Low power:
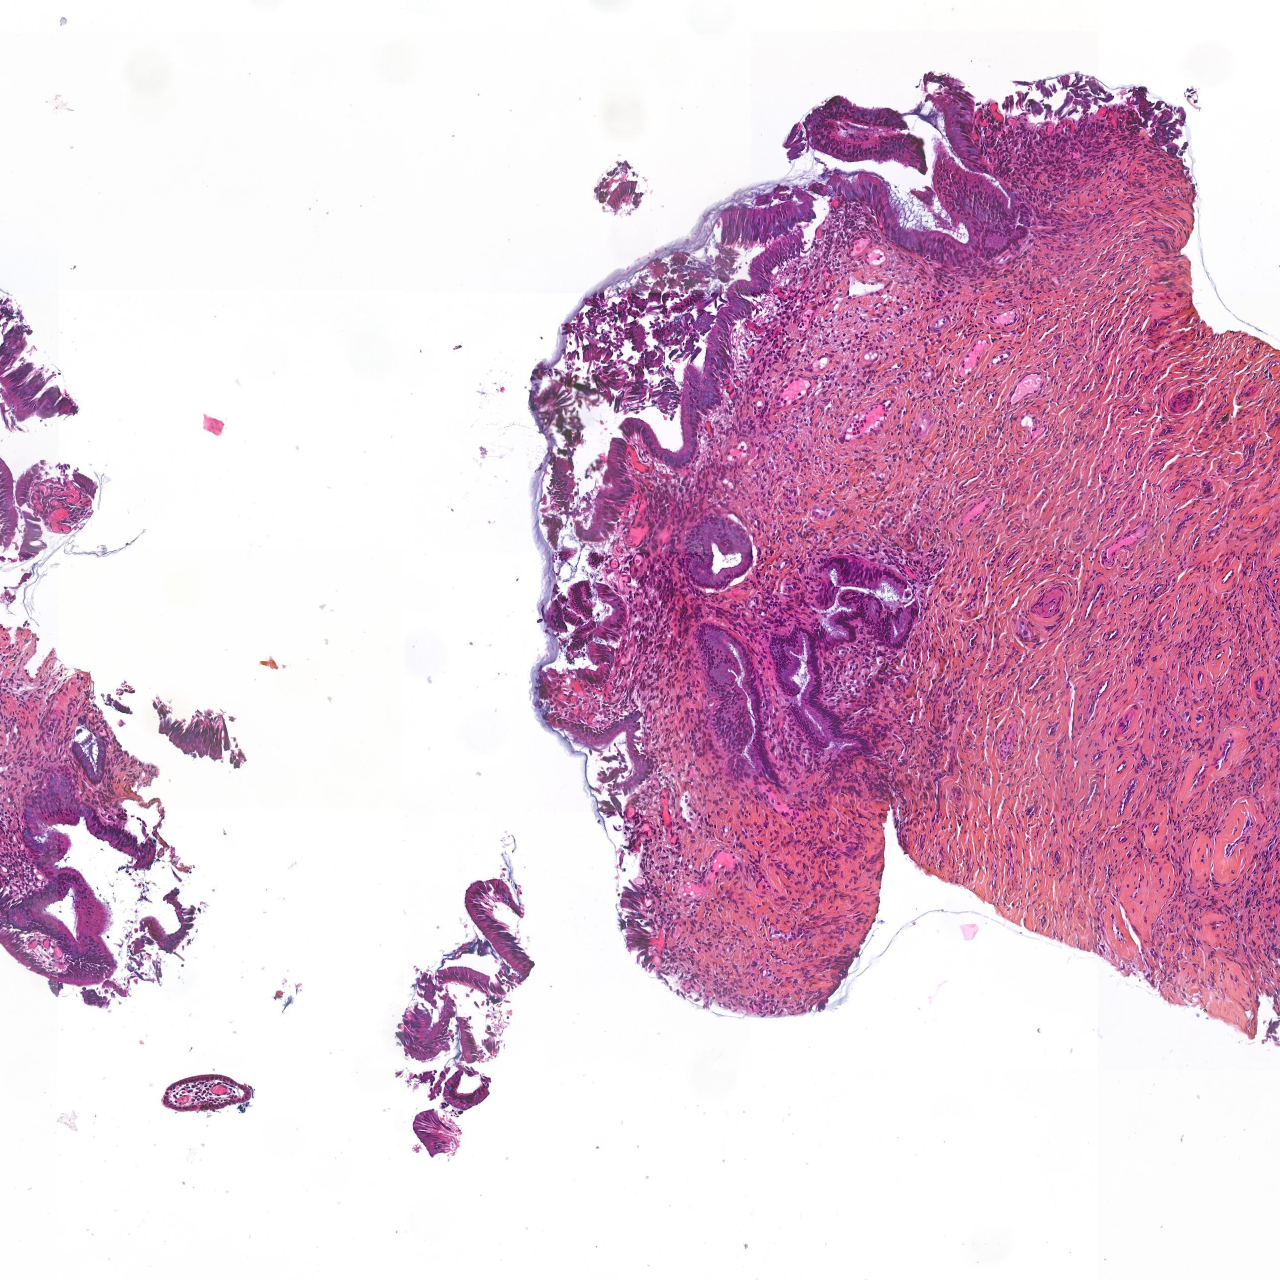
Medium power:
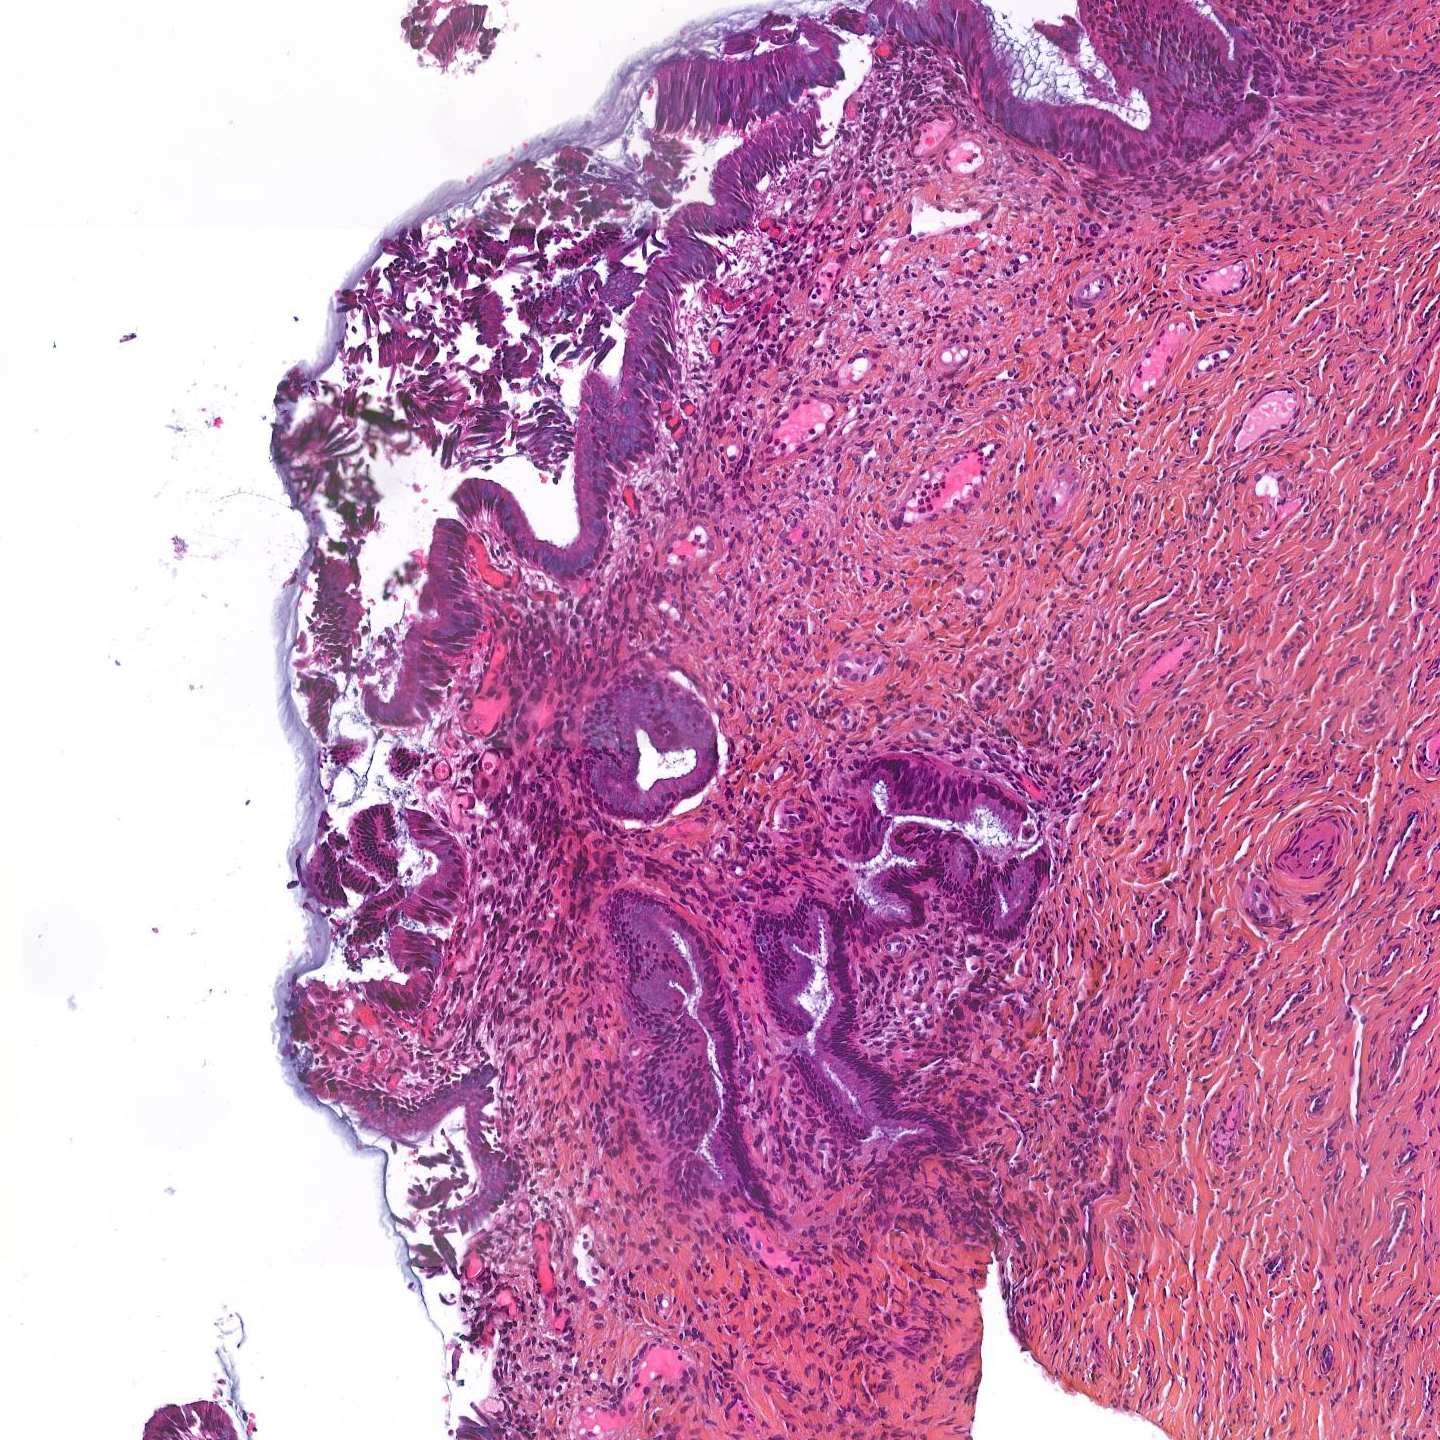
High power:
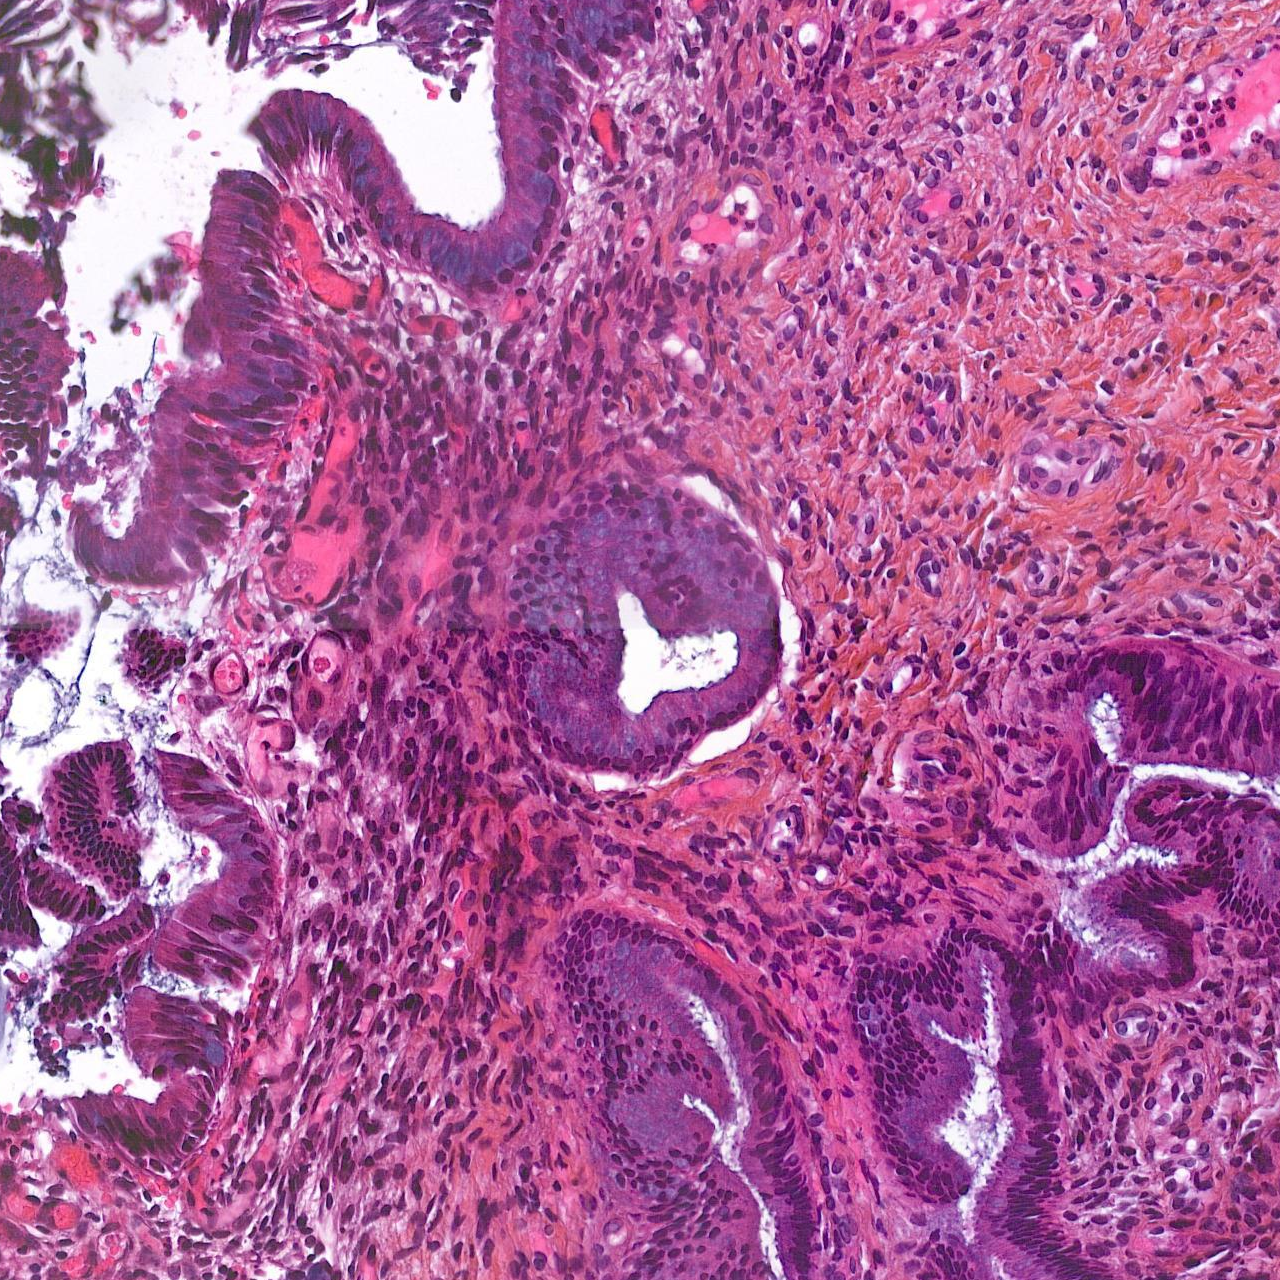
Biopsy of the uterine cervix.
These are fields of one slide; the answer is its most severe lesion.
Most severe finding on the slide: benign.